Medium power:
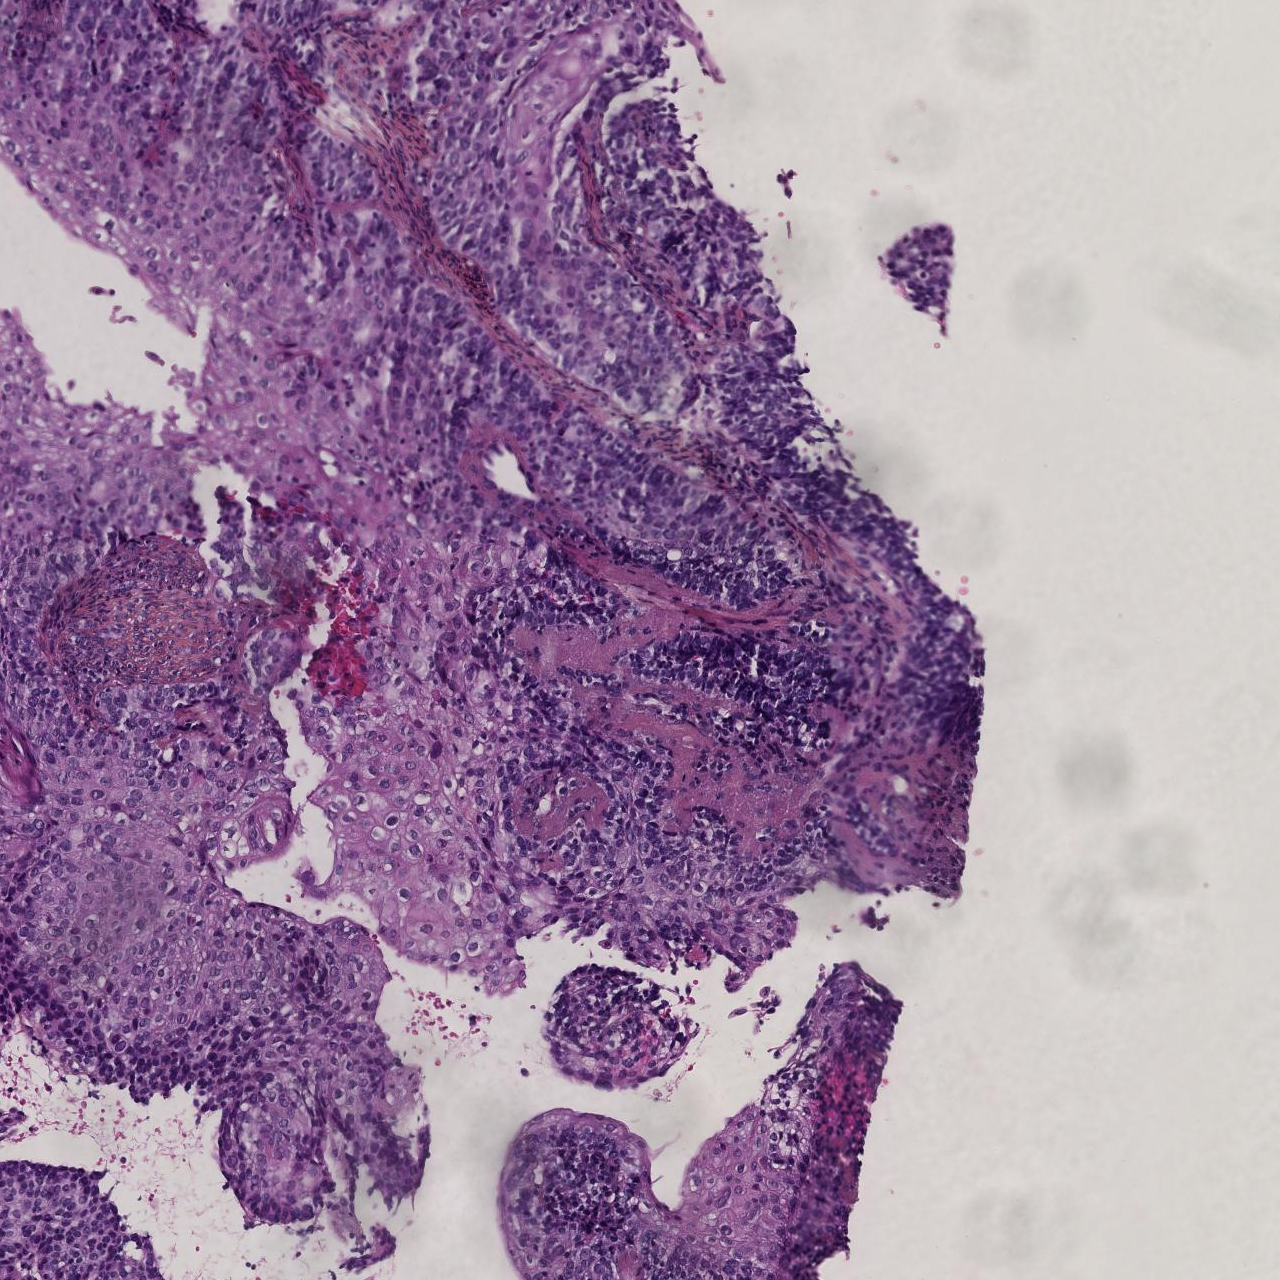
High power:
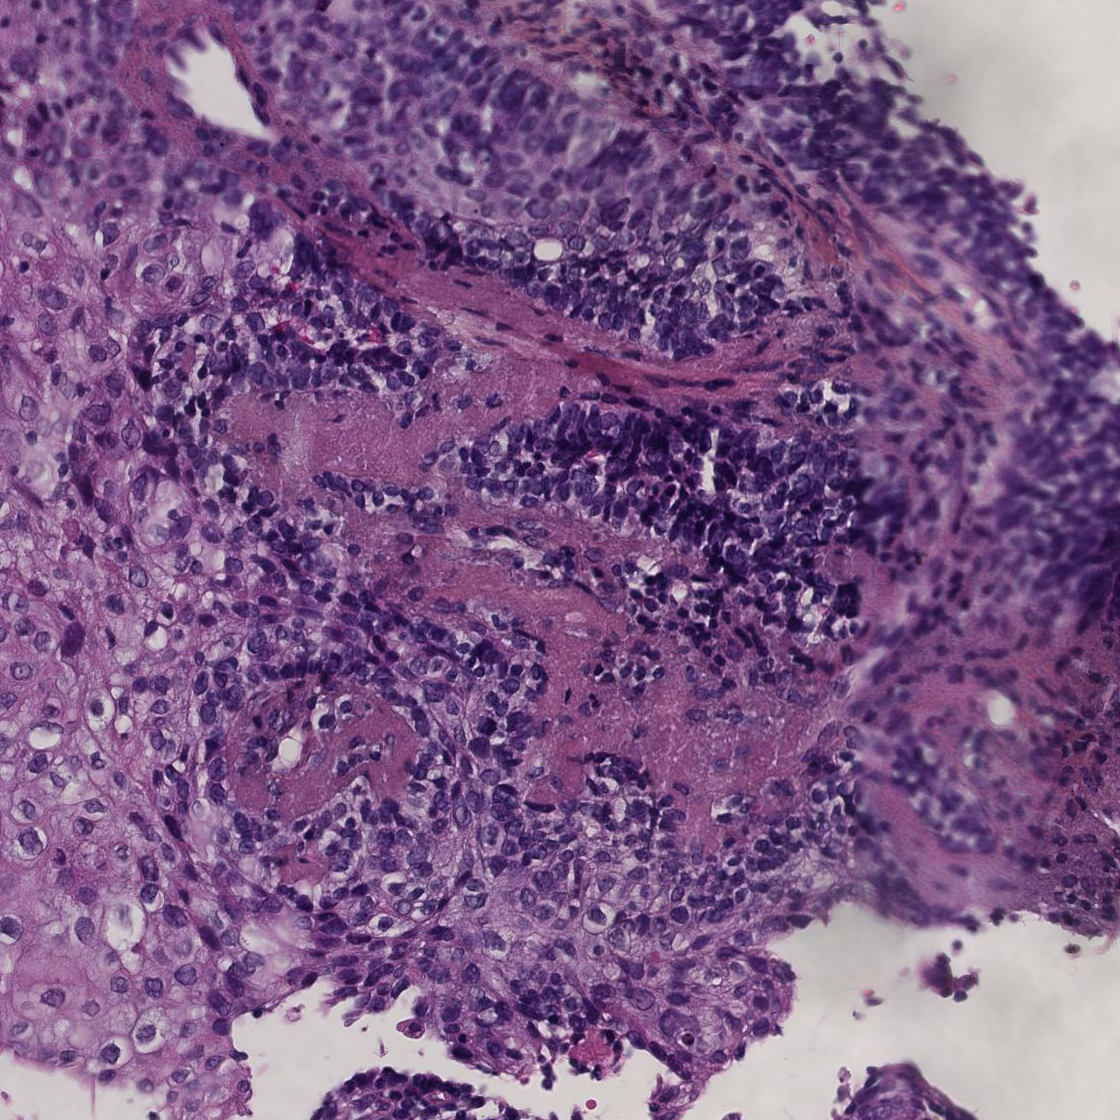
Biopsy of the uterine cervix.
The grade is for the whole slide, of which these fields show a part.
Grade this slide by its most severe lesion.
Invasive squamous carcinoma.